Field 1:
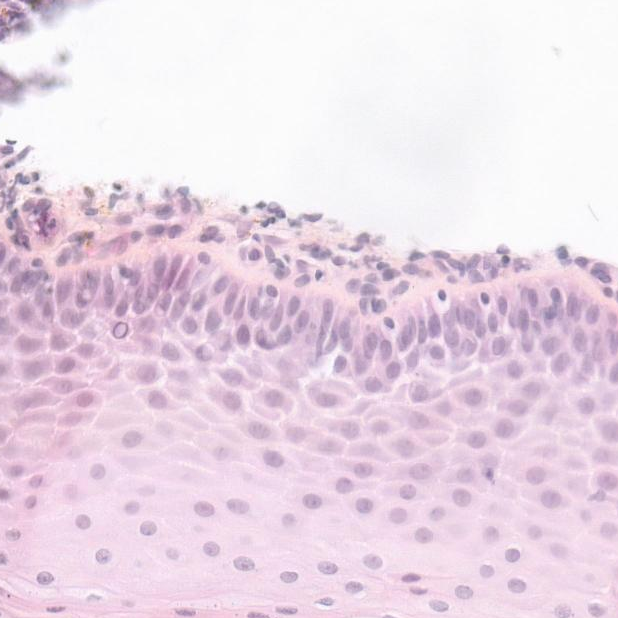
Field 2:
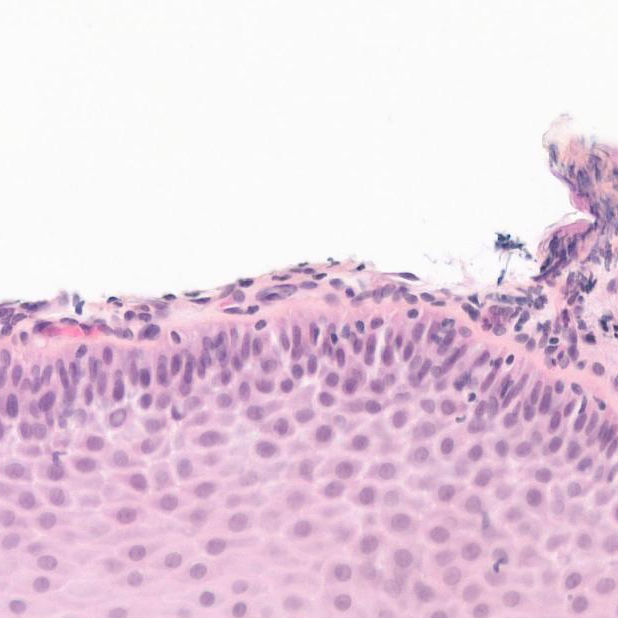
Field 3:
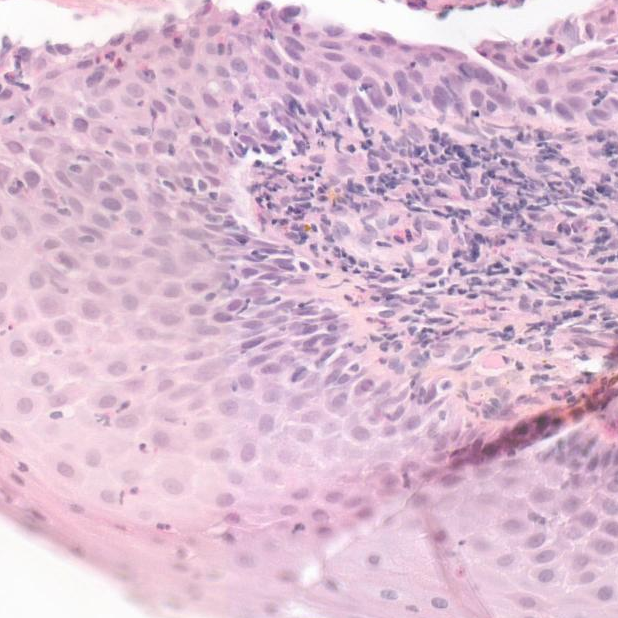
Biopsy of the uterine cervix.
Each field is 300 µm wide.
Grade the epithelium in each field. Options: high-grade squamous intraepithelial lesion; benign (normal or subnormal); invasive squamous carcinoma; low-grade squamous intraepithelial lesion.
Field 1: benign (normal or subnormal).
Field 2: benign (normal or subnormal).
Field 3: benign (normal or subnormal).